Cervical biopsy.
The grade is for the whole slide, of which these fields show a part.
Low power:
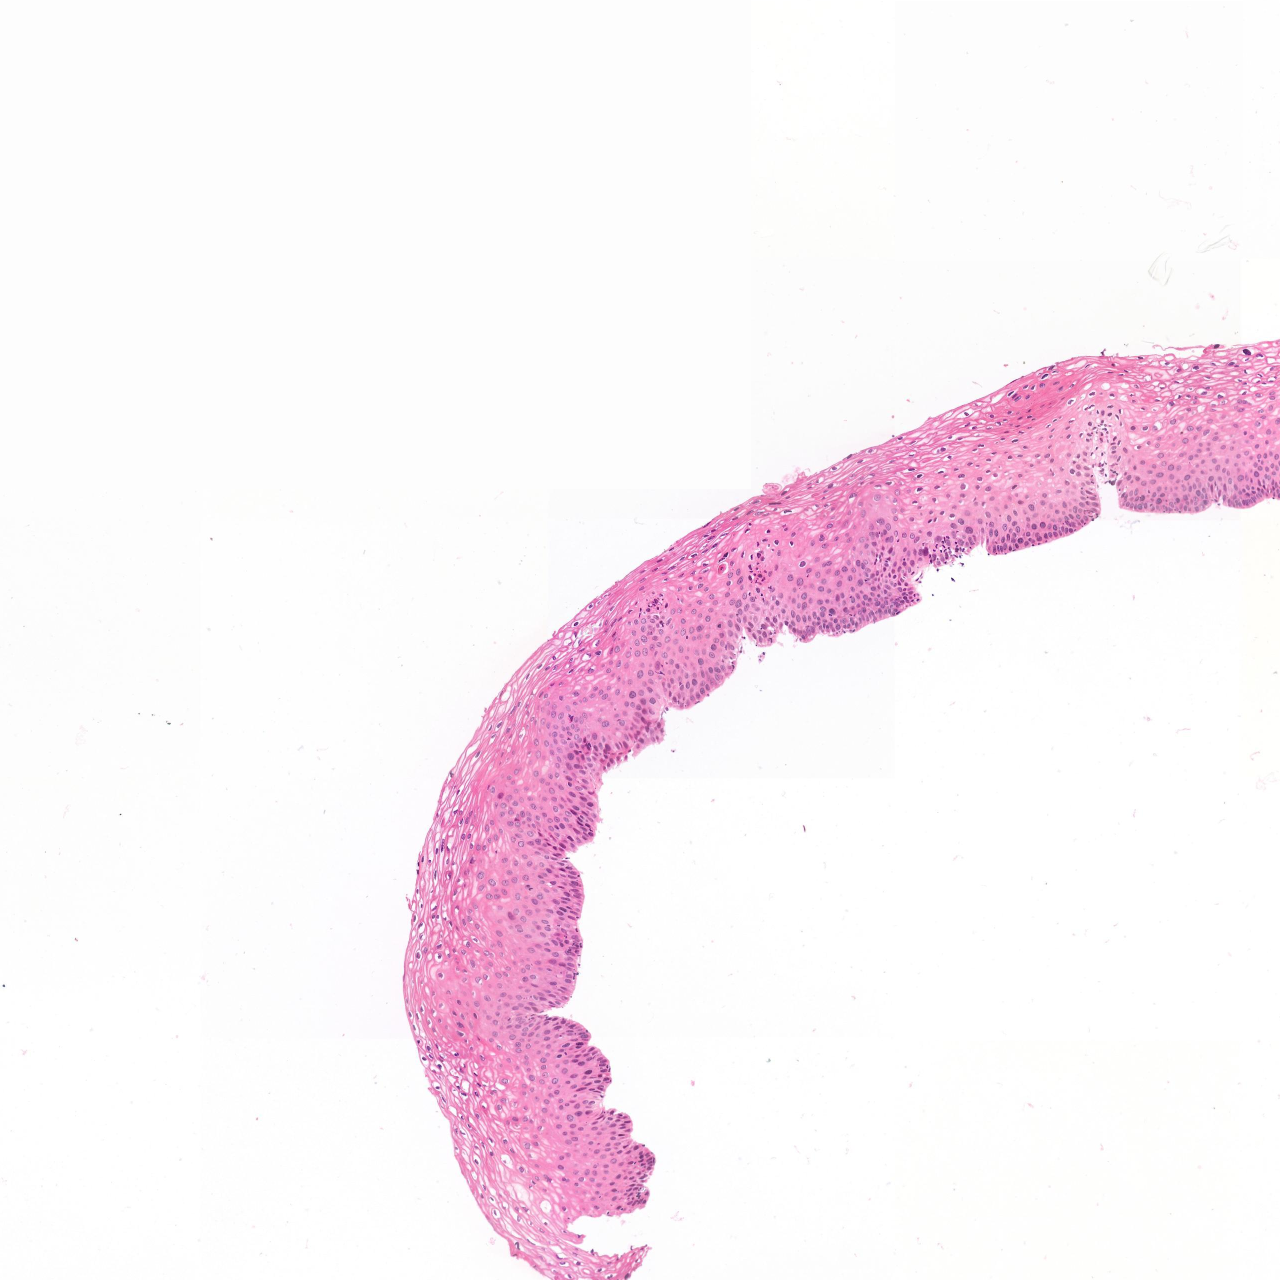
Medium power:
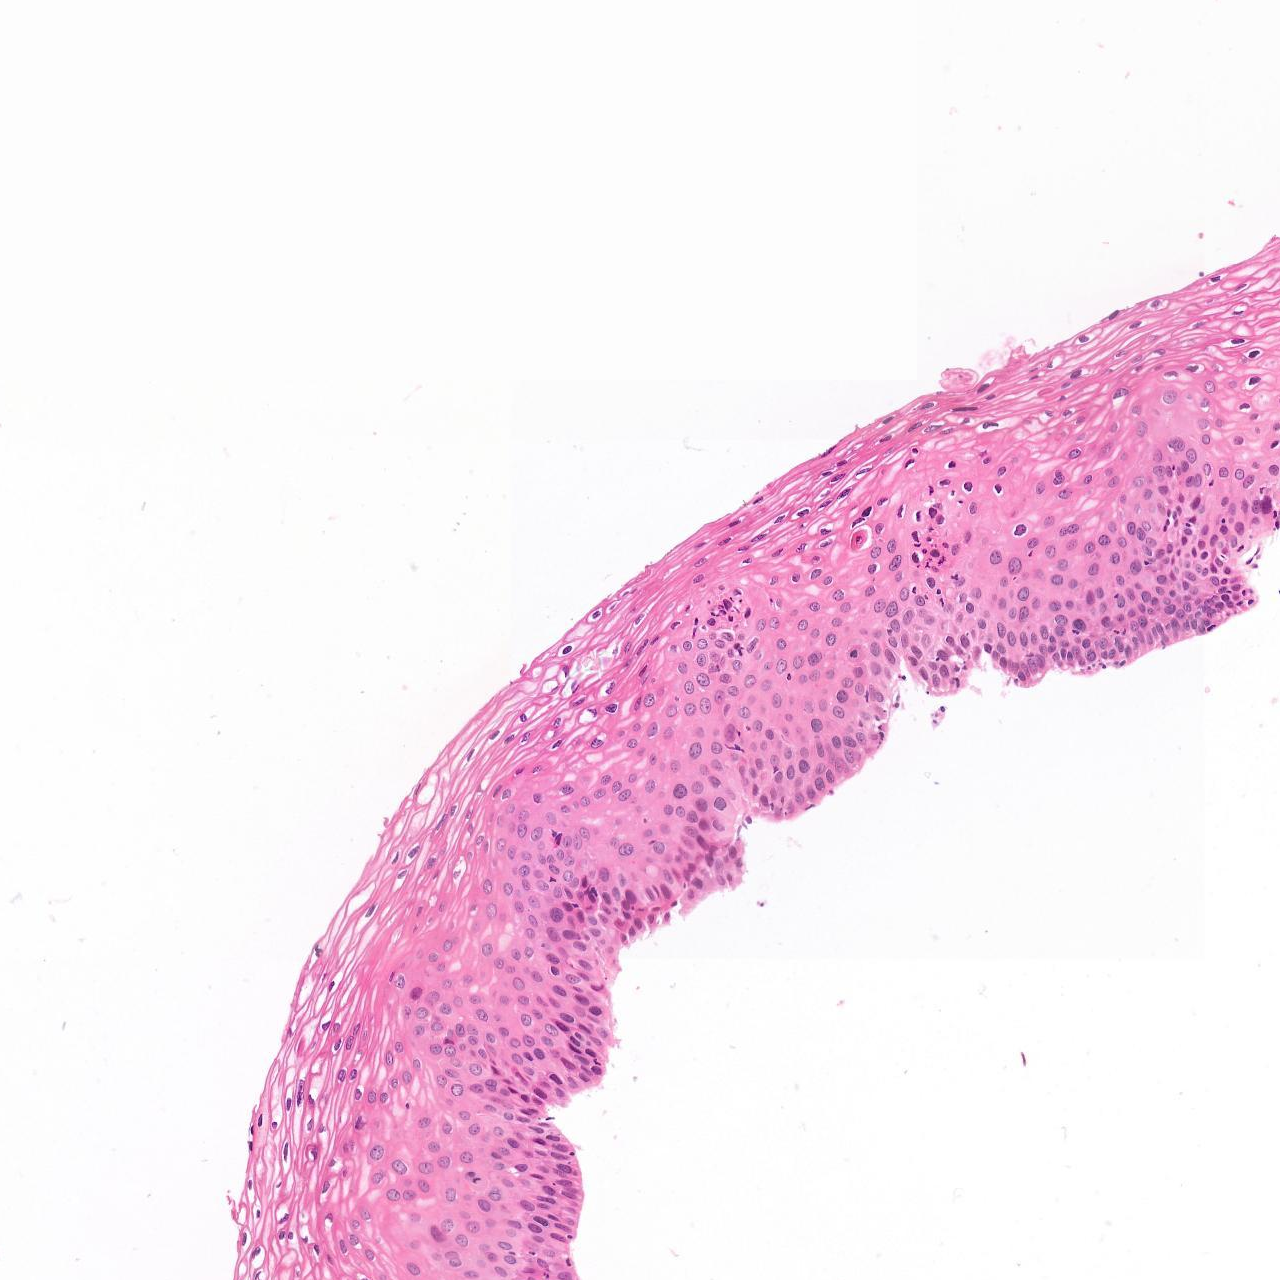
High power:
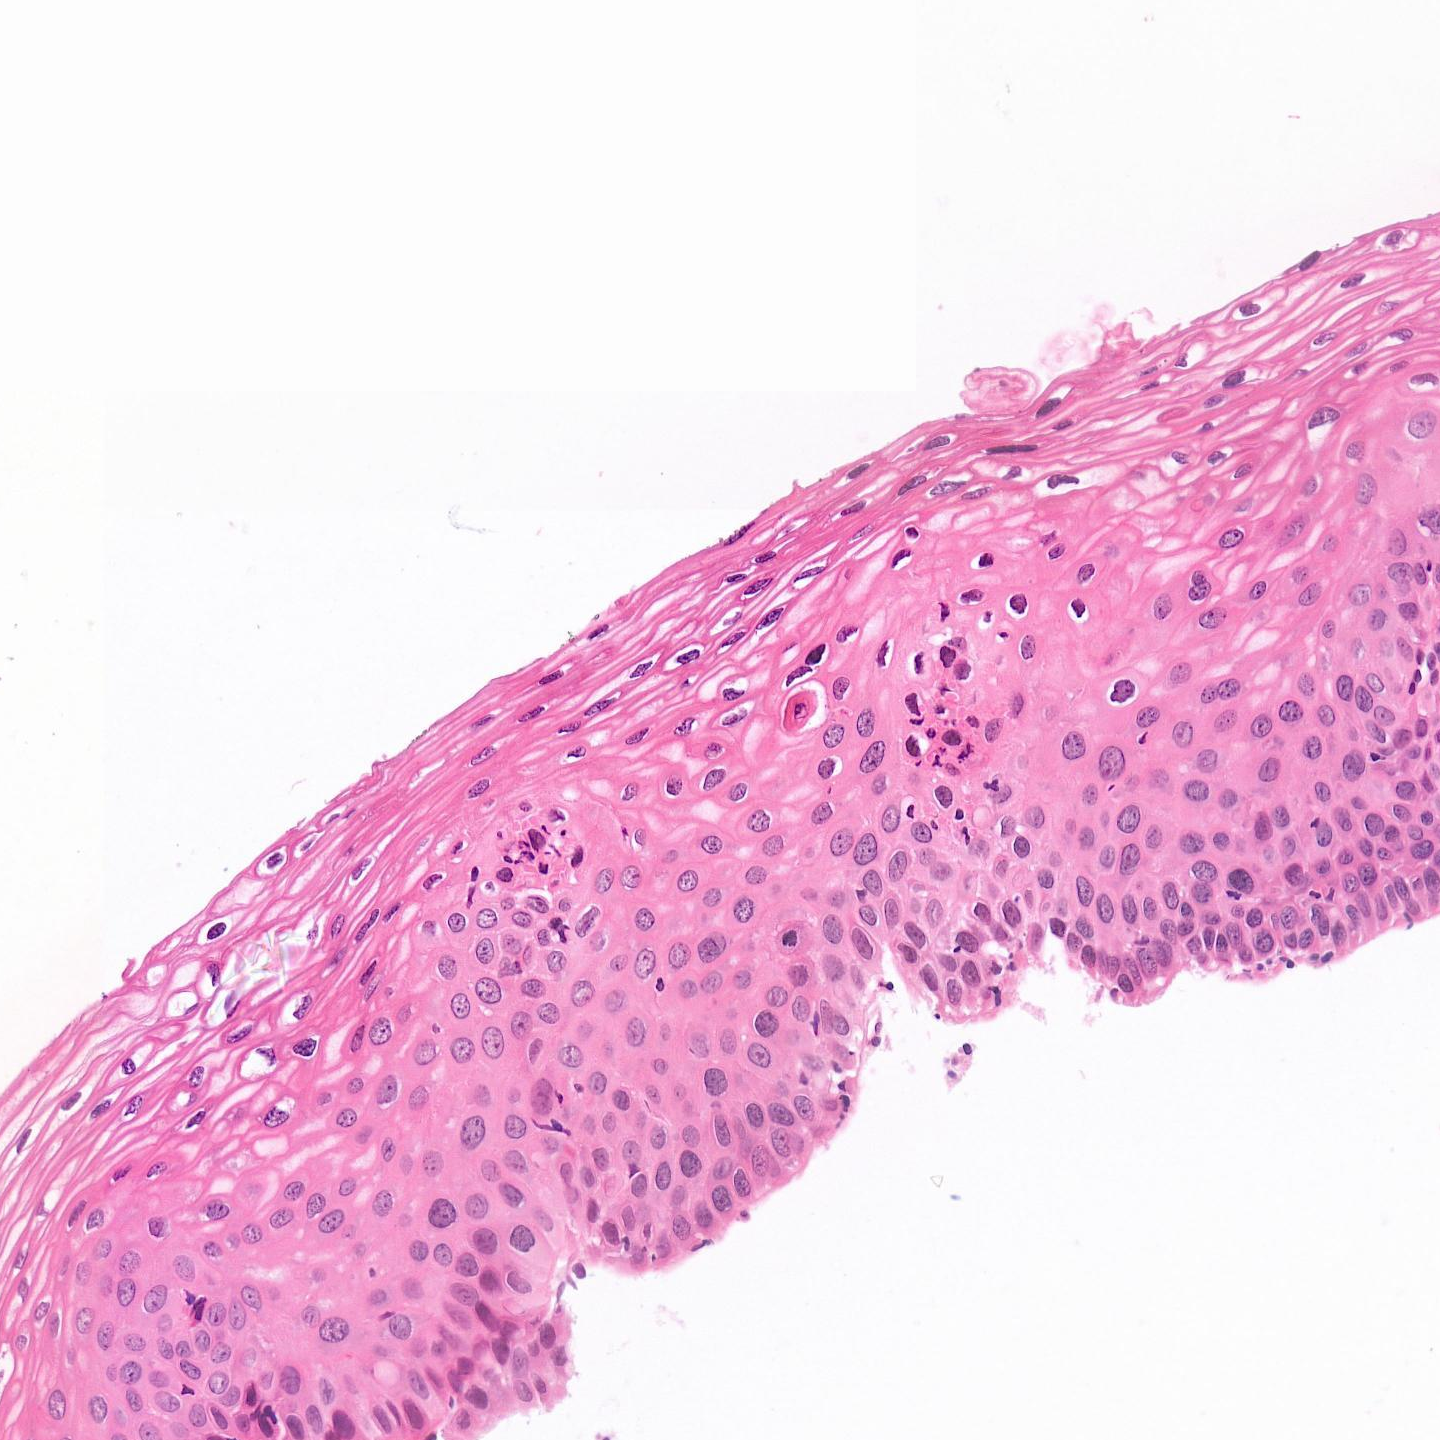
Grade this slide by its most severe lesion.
LSIL (low-grade squamous intraepithelial lesion).